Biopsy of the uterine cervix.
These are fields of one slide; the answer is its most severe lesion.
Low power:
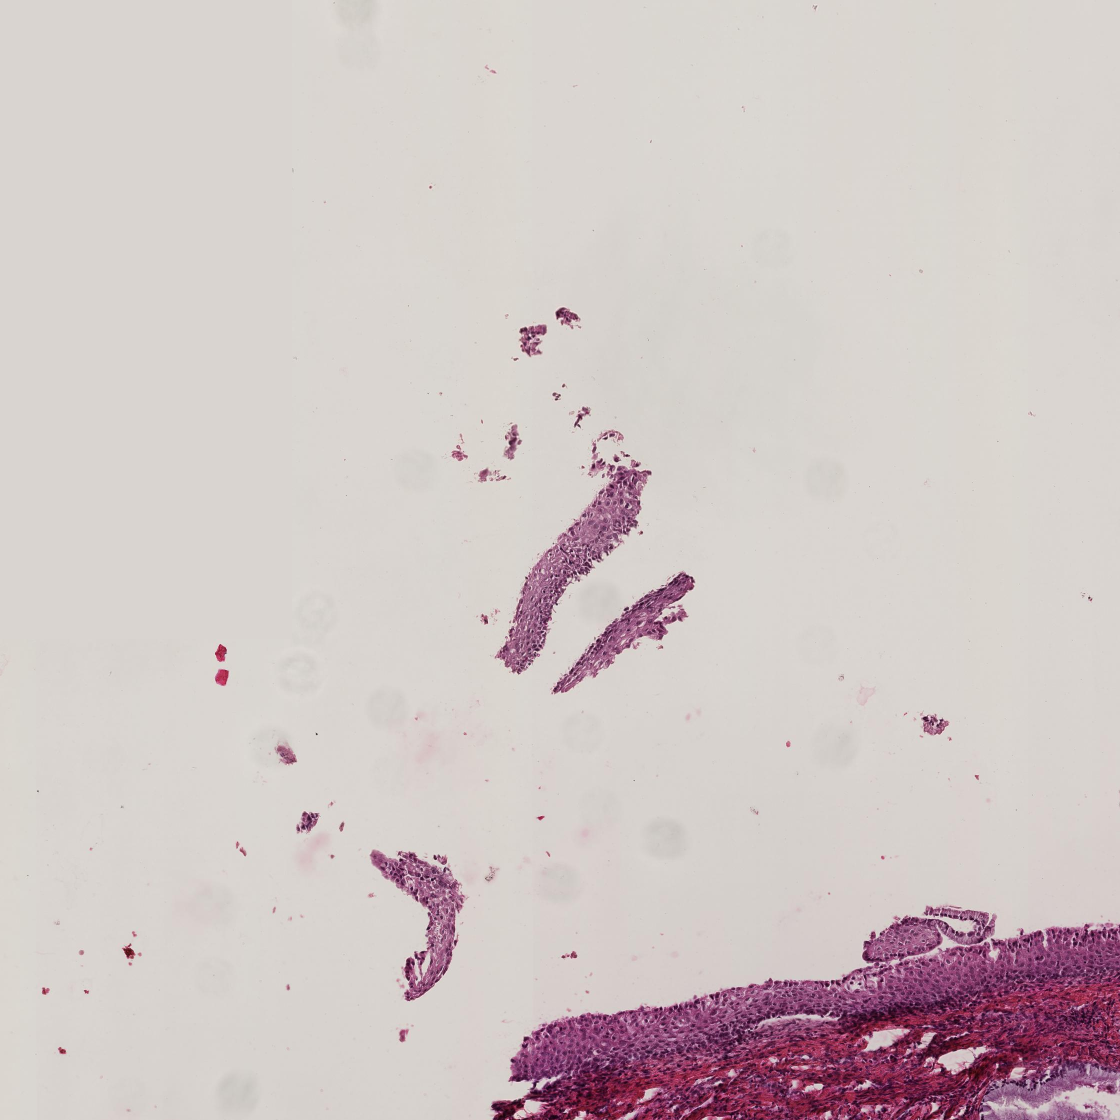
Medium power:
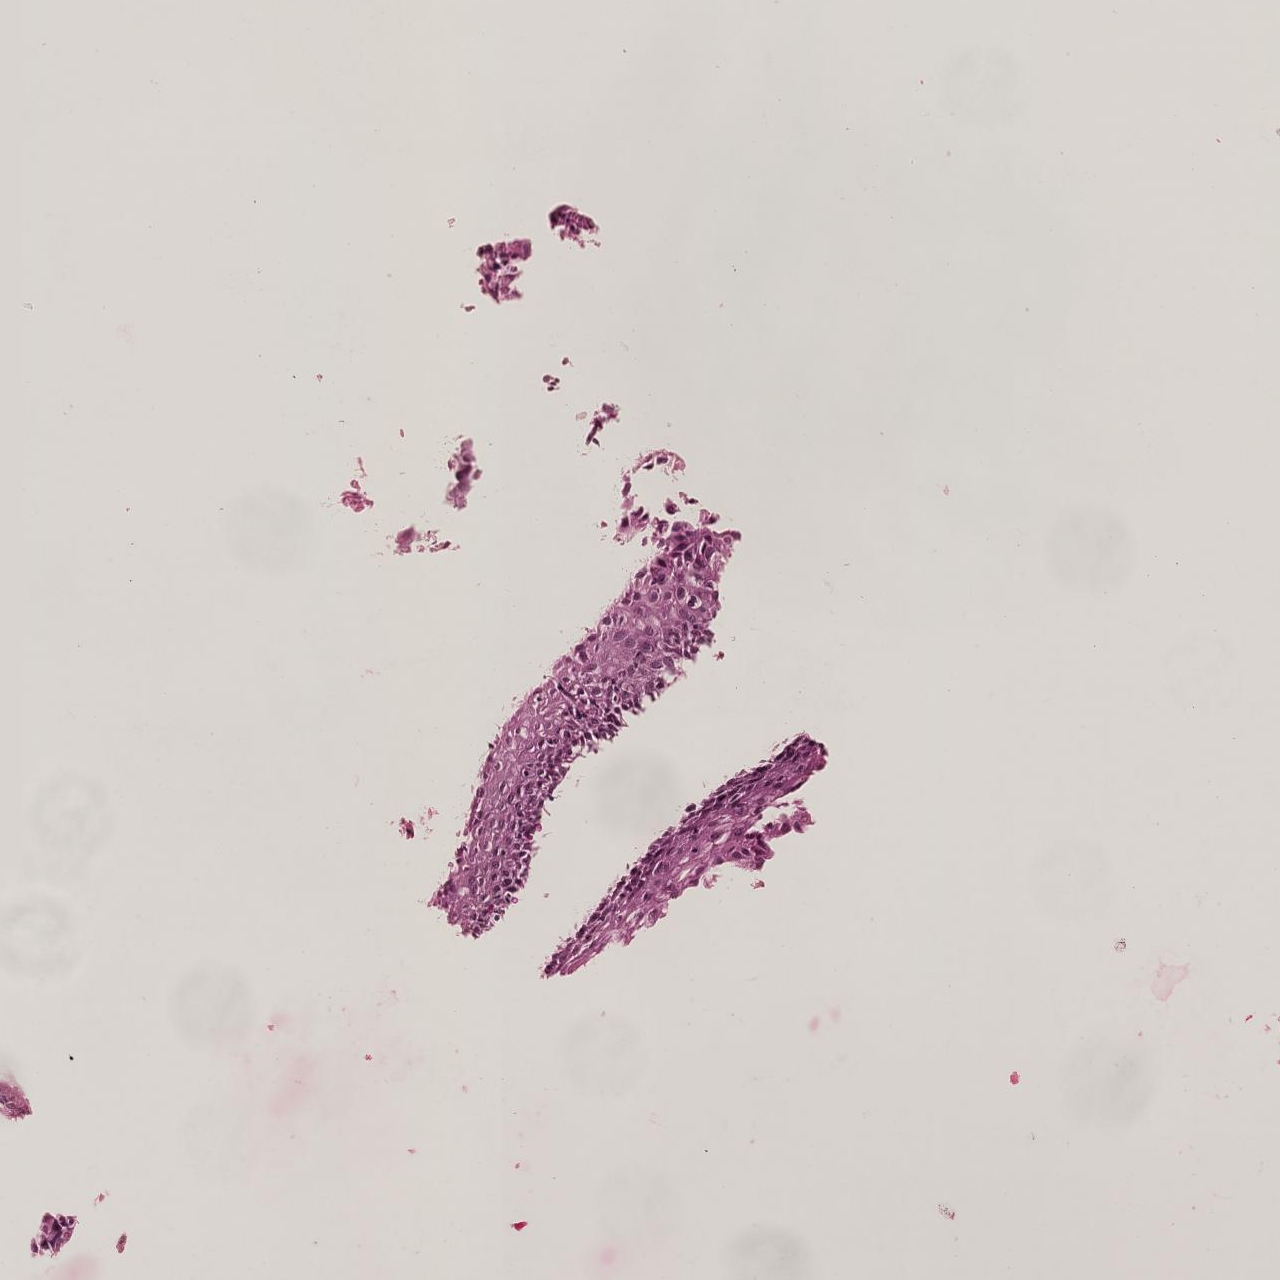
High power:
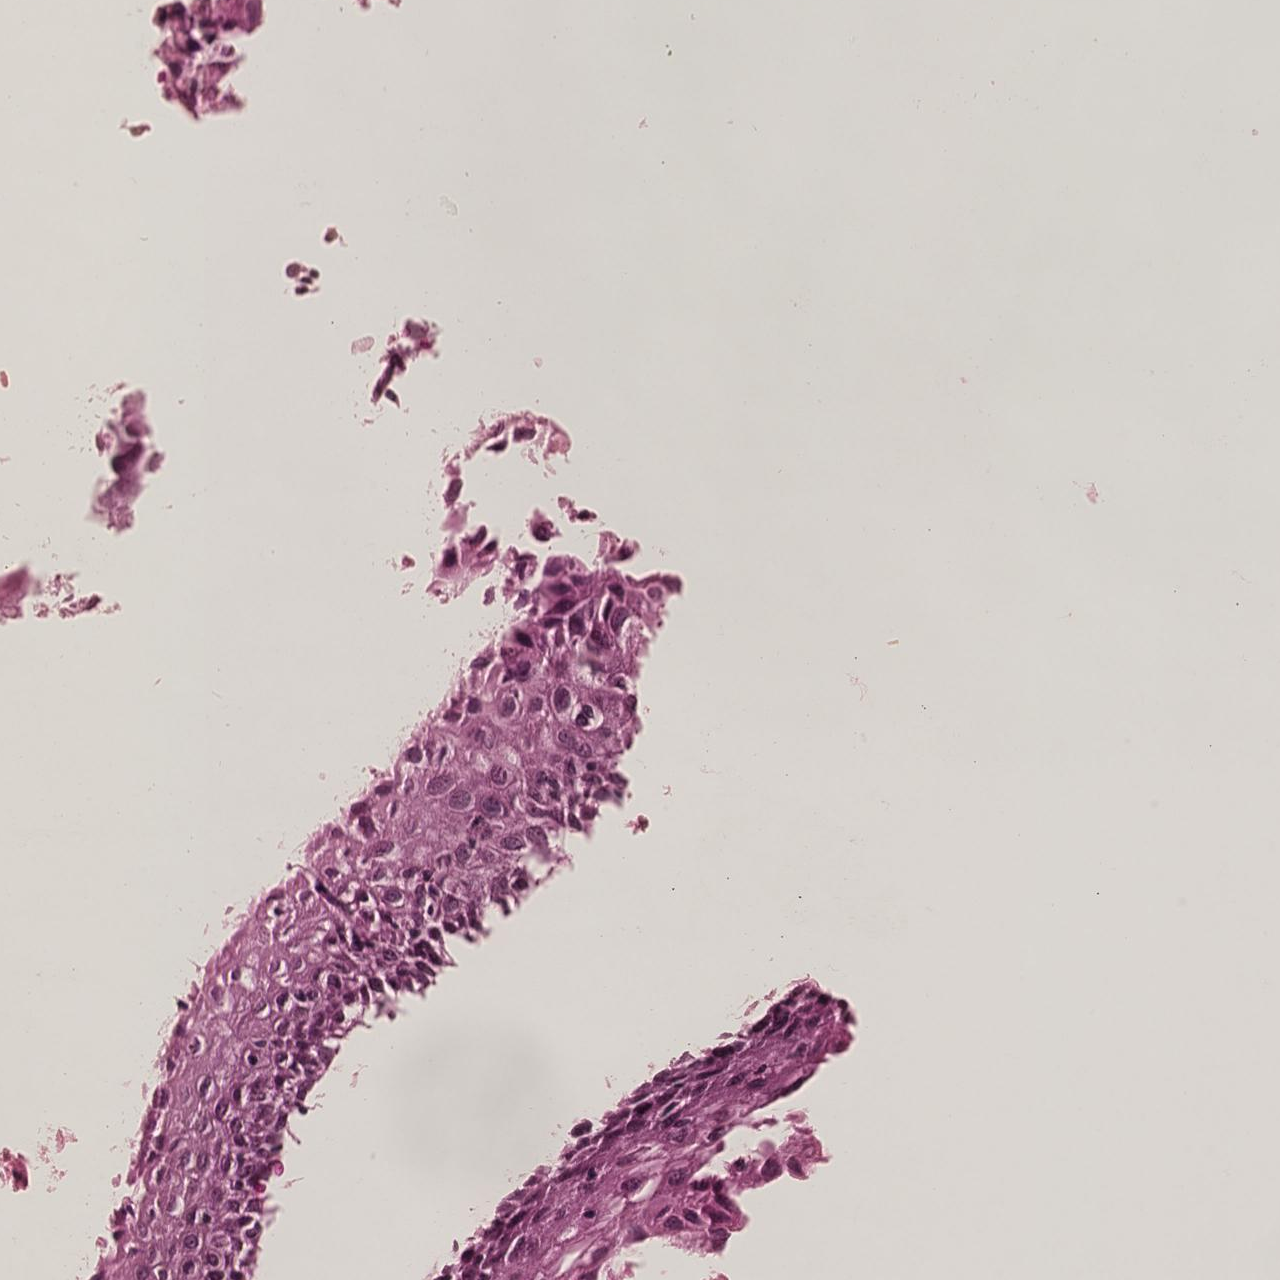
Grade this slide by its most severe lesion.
LSIL (low-grade squamous intraepithelial lesion).